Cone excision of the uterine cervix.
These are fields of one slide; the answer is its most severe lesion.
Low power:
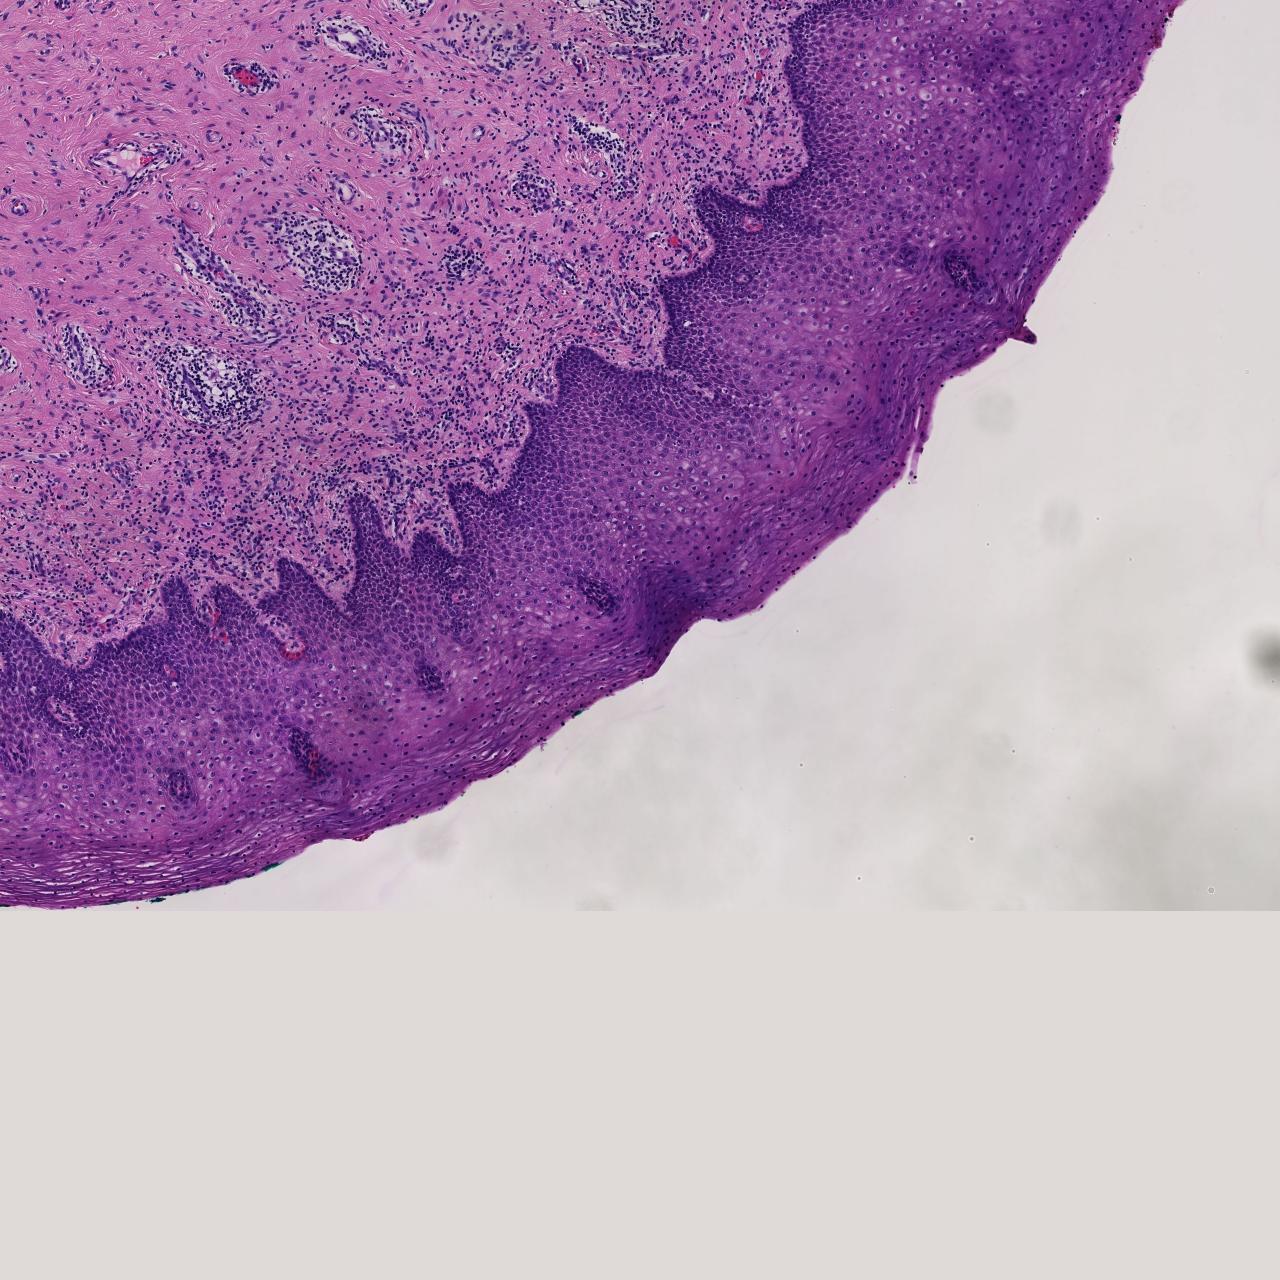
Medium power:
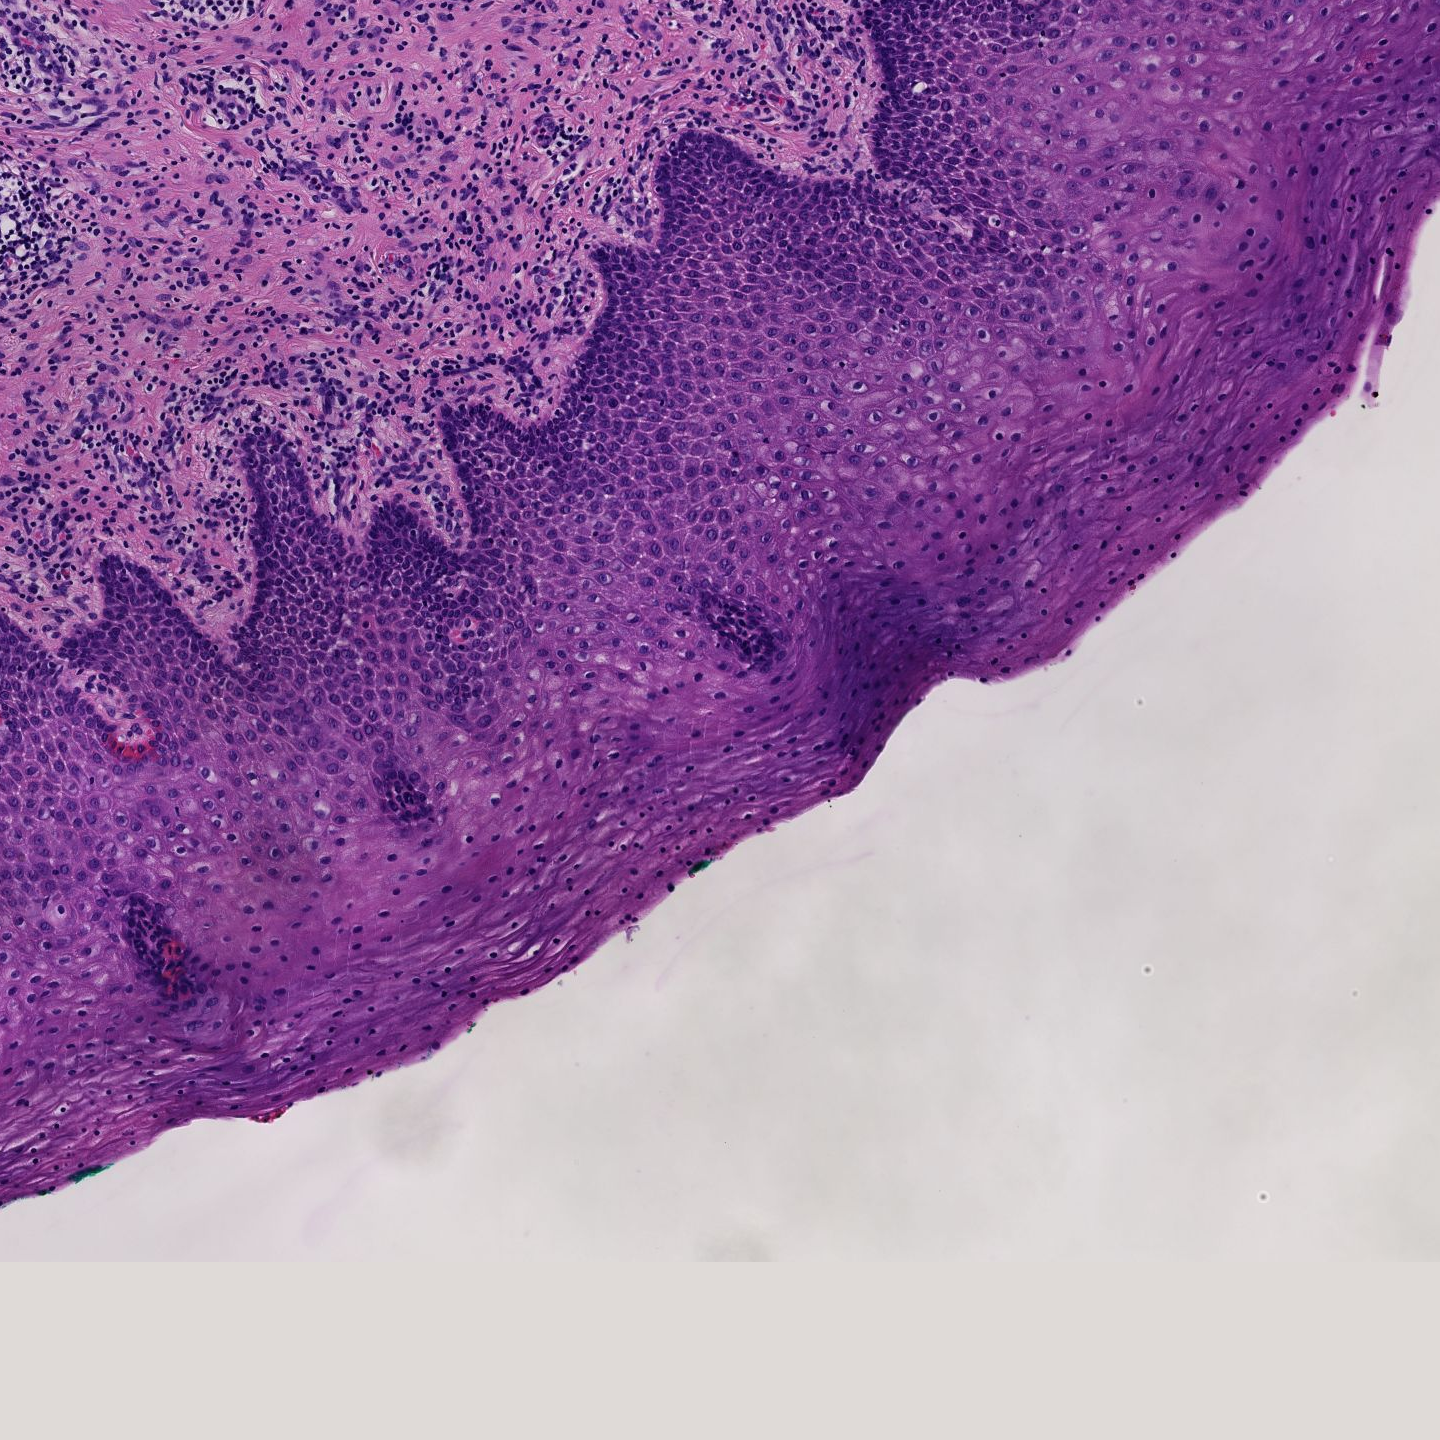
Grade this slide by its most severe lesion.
Benign (normal or subnormal).